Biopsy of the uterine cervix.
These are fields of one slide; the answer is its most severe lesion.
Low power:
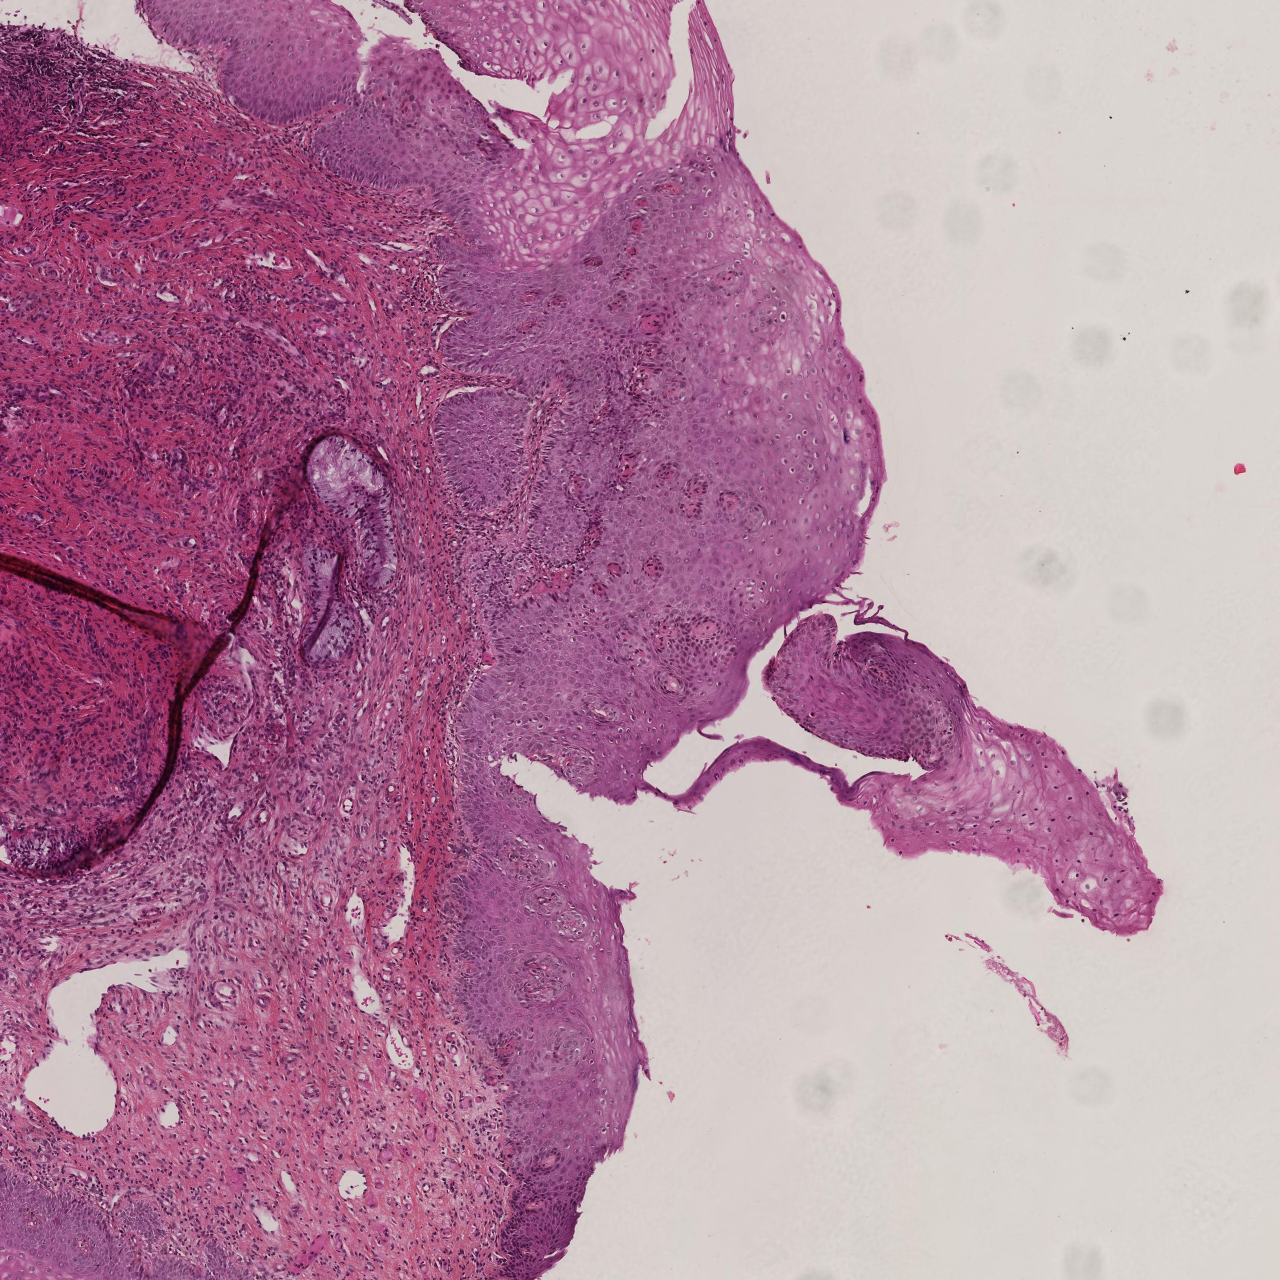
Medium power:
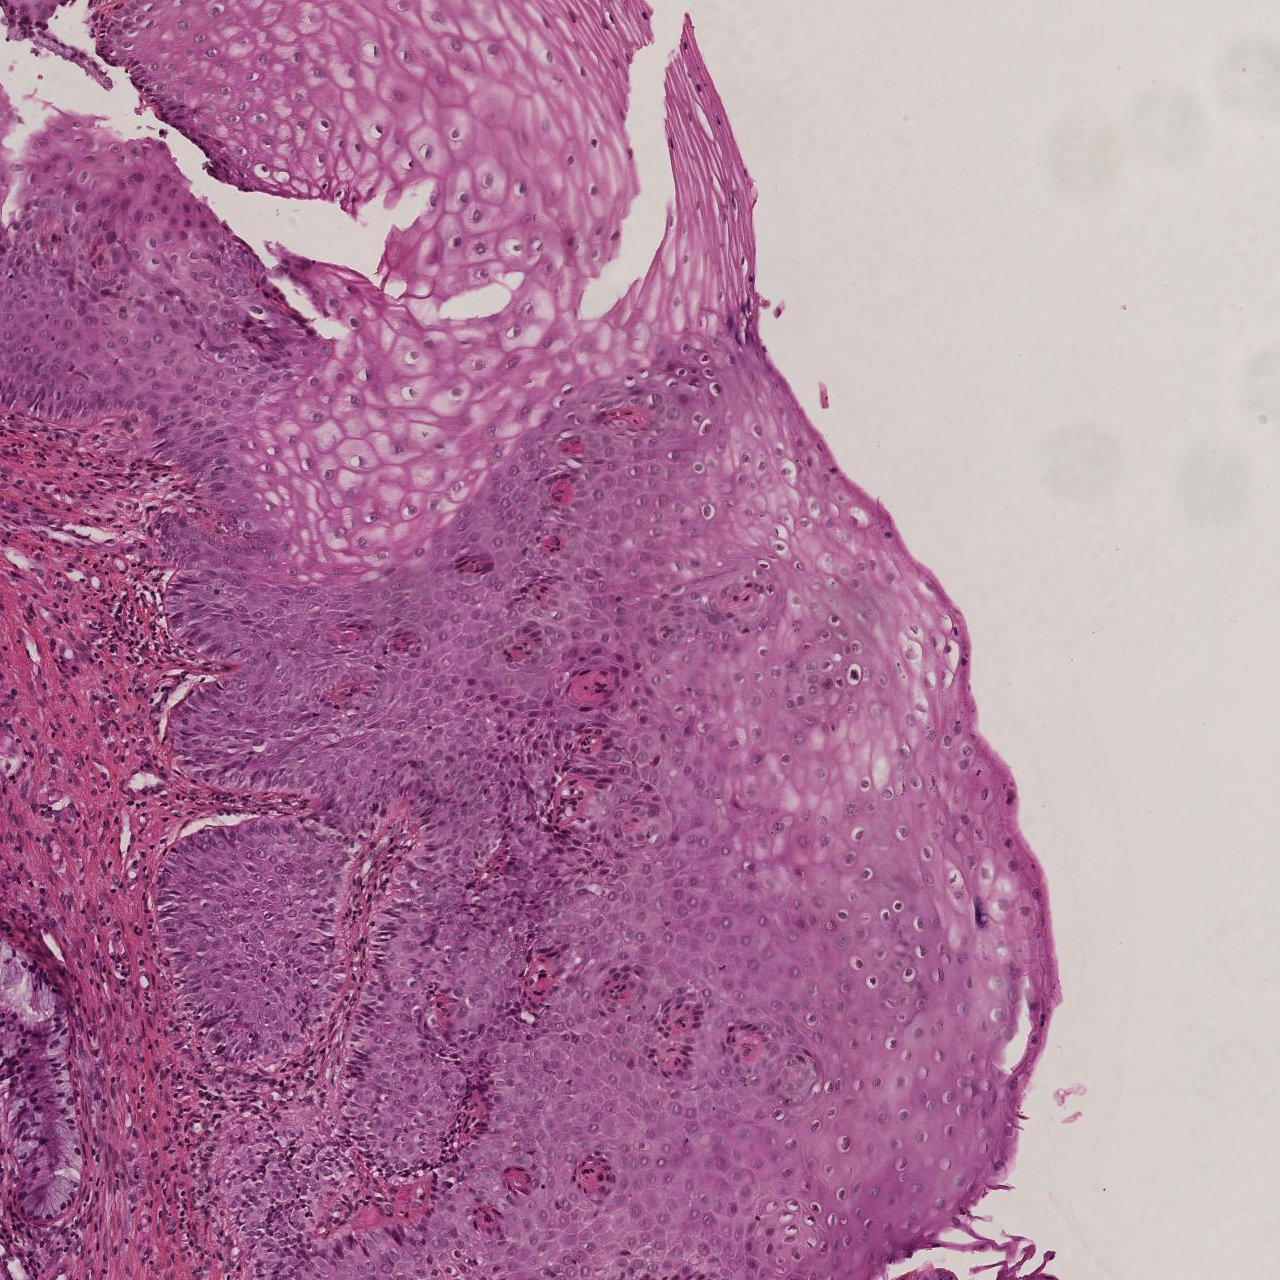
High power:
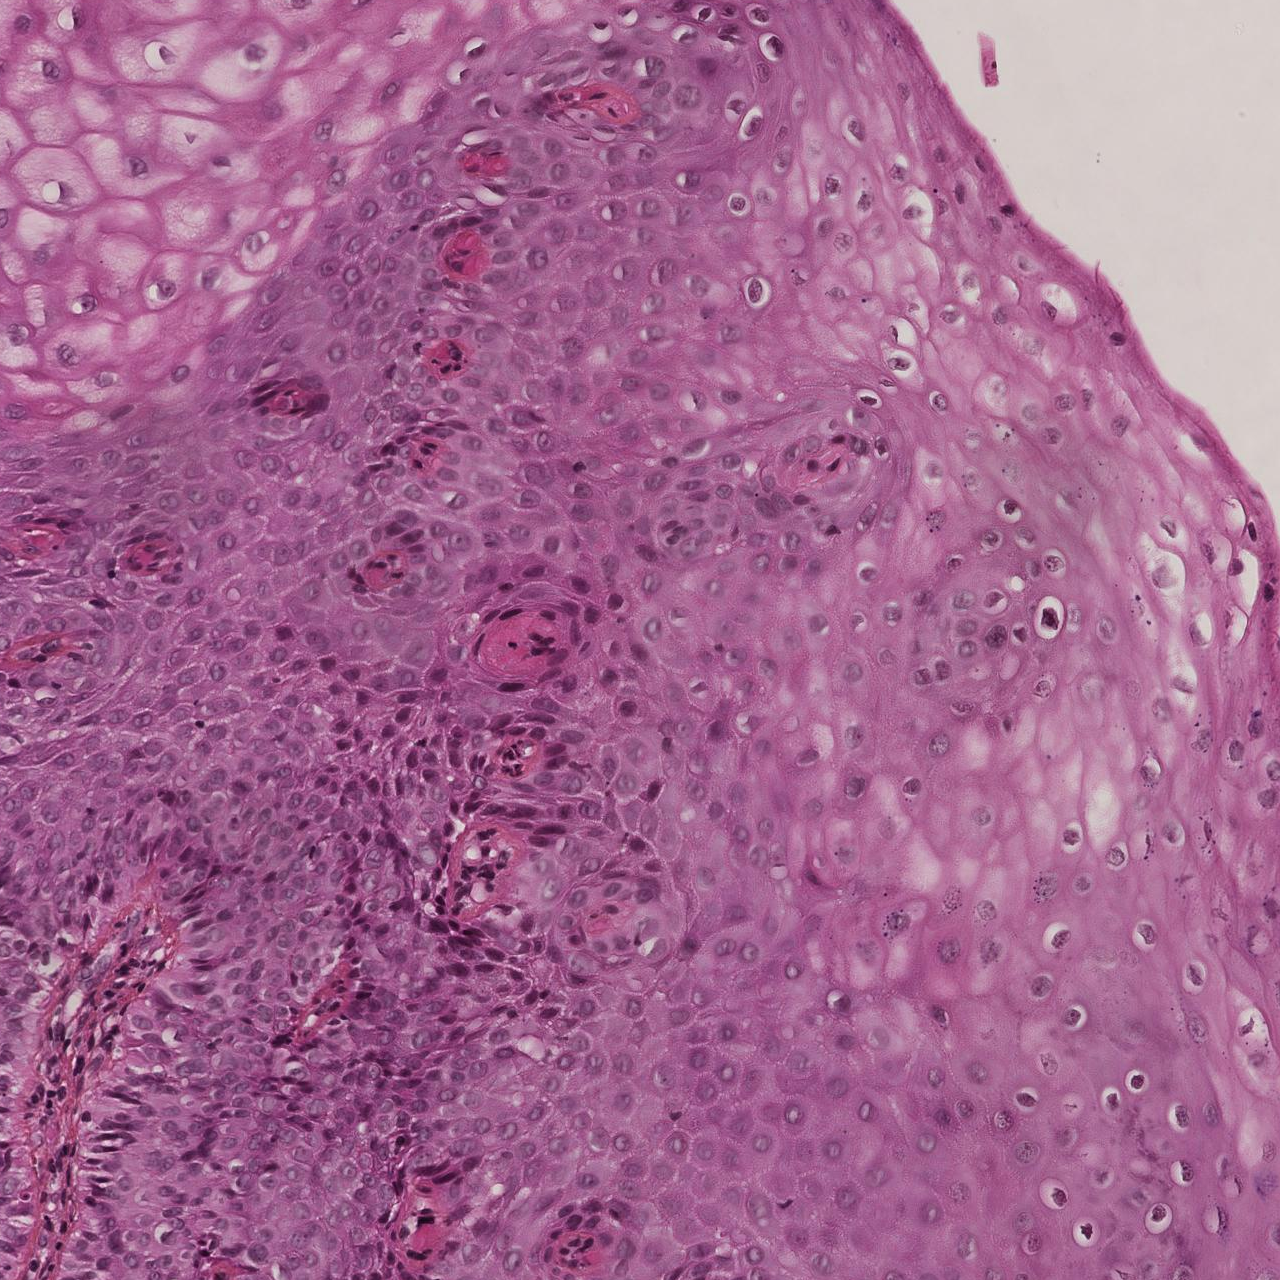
Most severe finding on the slide: low-grade squamous intraepithelial lesion.